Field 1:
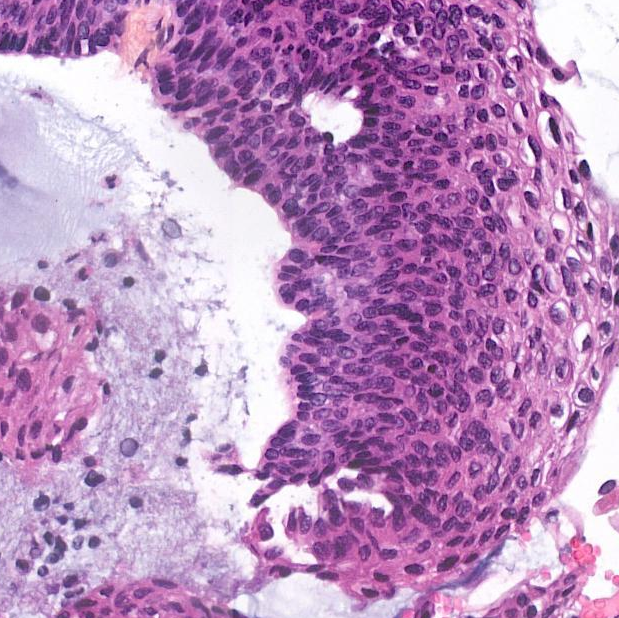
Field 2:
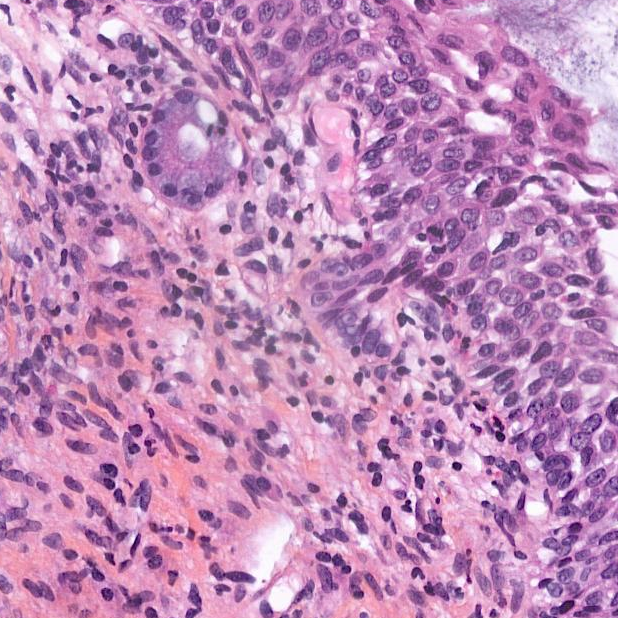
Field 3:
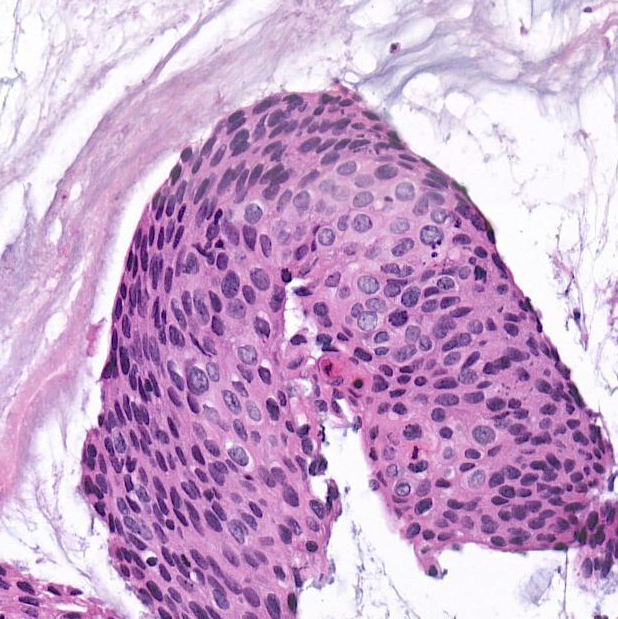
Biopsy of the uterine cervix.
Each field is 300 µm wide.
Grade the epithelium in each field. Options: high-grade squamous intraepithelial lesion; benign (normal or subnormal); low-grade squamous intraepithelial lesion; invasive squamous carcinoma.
Field 1: high-grade squamous intraepithelial lesion.
Field 2: high-grade squamous intraepithelial lesion.
Field 3: high-grade squamous intraepithelial lesion.